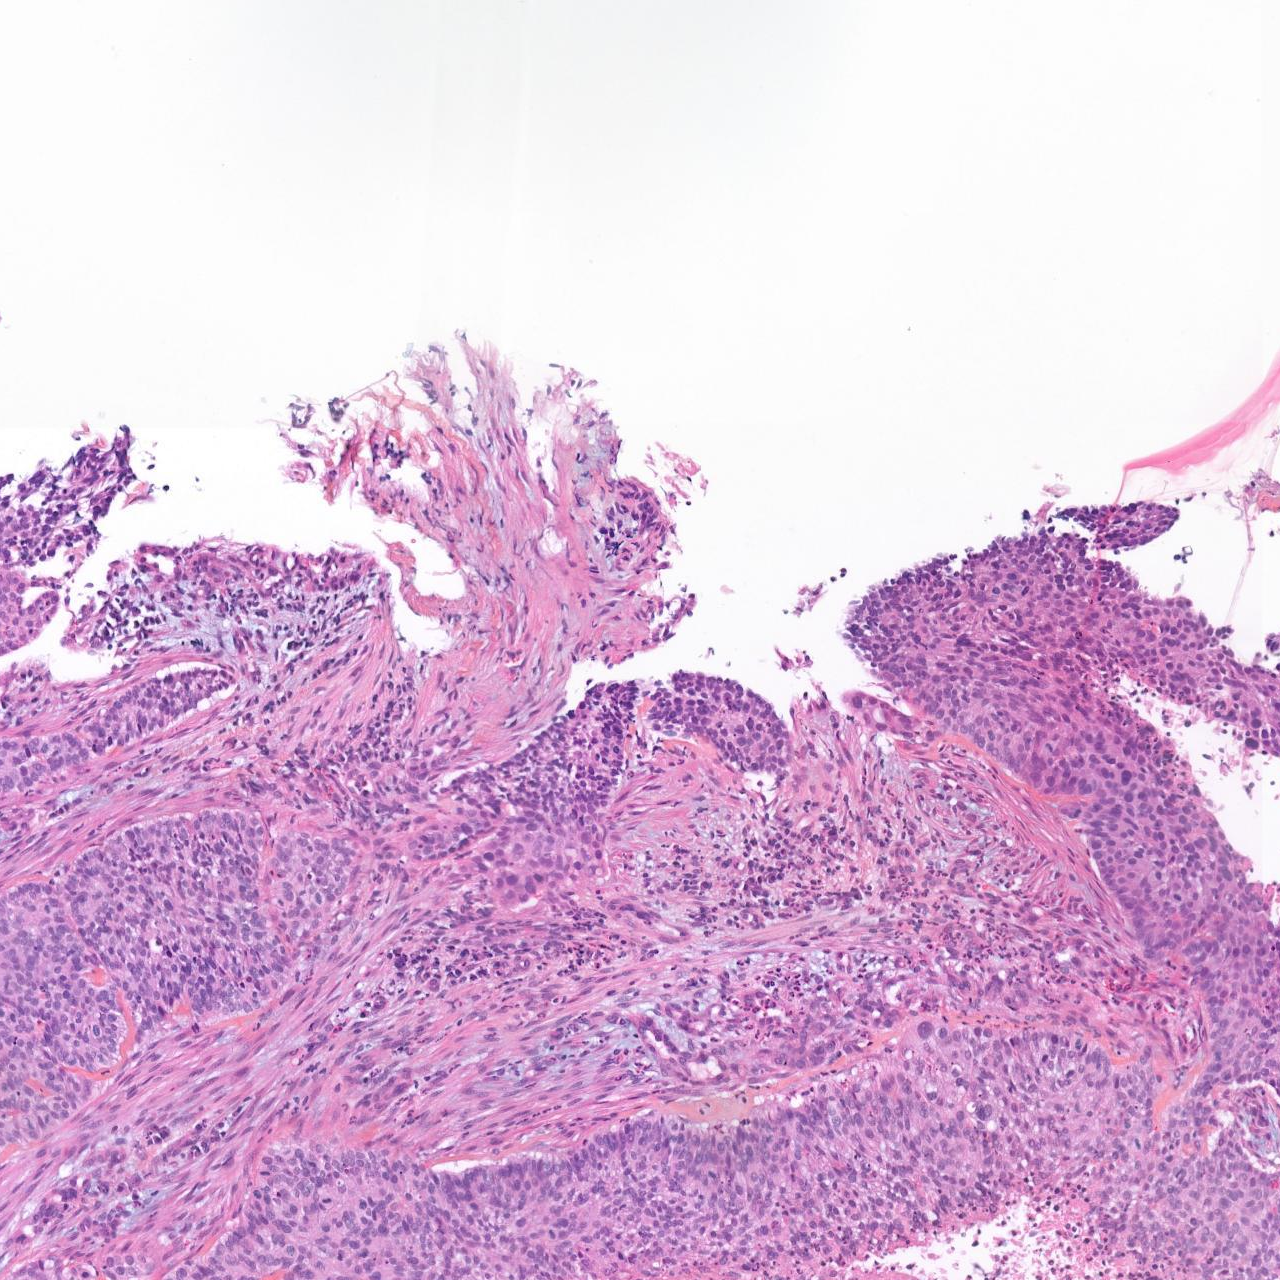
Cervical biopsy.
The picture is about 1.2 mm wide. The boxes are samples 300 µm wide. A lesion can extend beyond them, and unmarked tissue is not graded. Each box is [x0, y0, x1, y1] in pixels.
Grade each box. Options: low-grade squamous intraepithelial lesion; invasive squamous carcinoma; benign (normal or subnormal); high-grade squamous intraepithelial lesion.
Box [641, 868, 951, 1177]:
Invasive squamous carcinoma.
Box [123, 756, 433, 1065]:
Invasive squamous carcinoma.